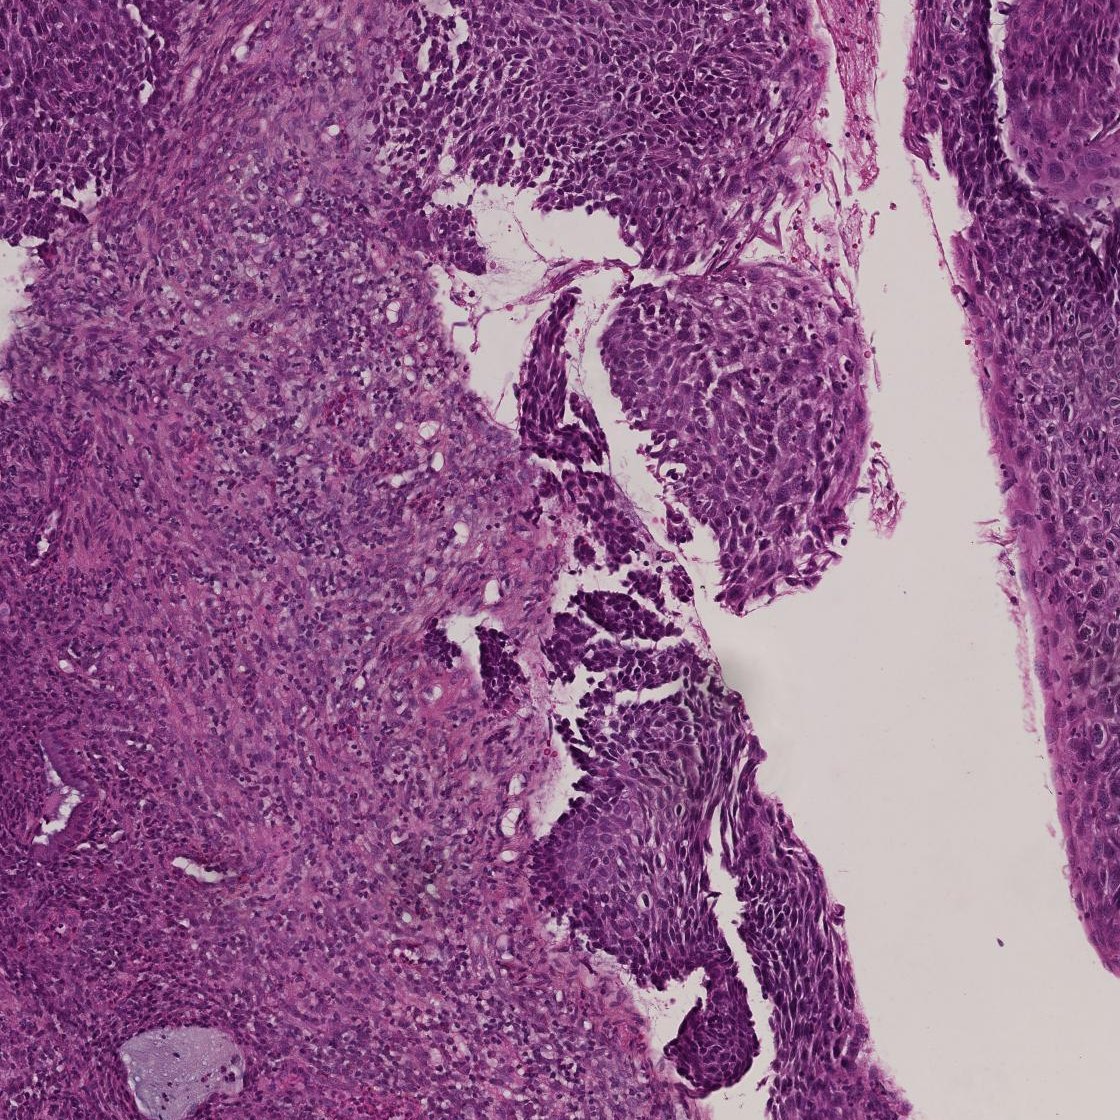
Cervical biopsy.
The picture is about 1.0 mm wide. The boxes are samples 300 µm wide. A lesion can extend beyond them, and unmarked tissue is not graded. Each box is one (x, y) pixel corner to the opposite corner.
High-grade squamous intraepithelial lesion: (627, 322) to (958, 653); (467, 764) to (798, 1095)